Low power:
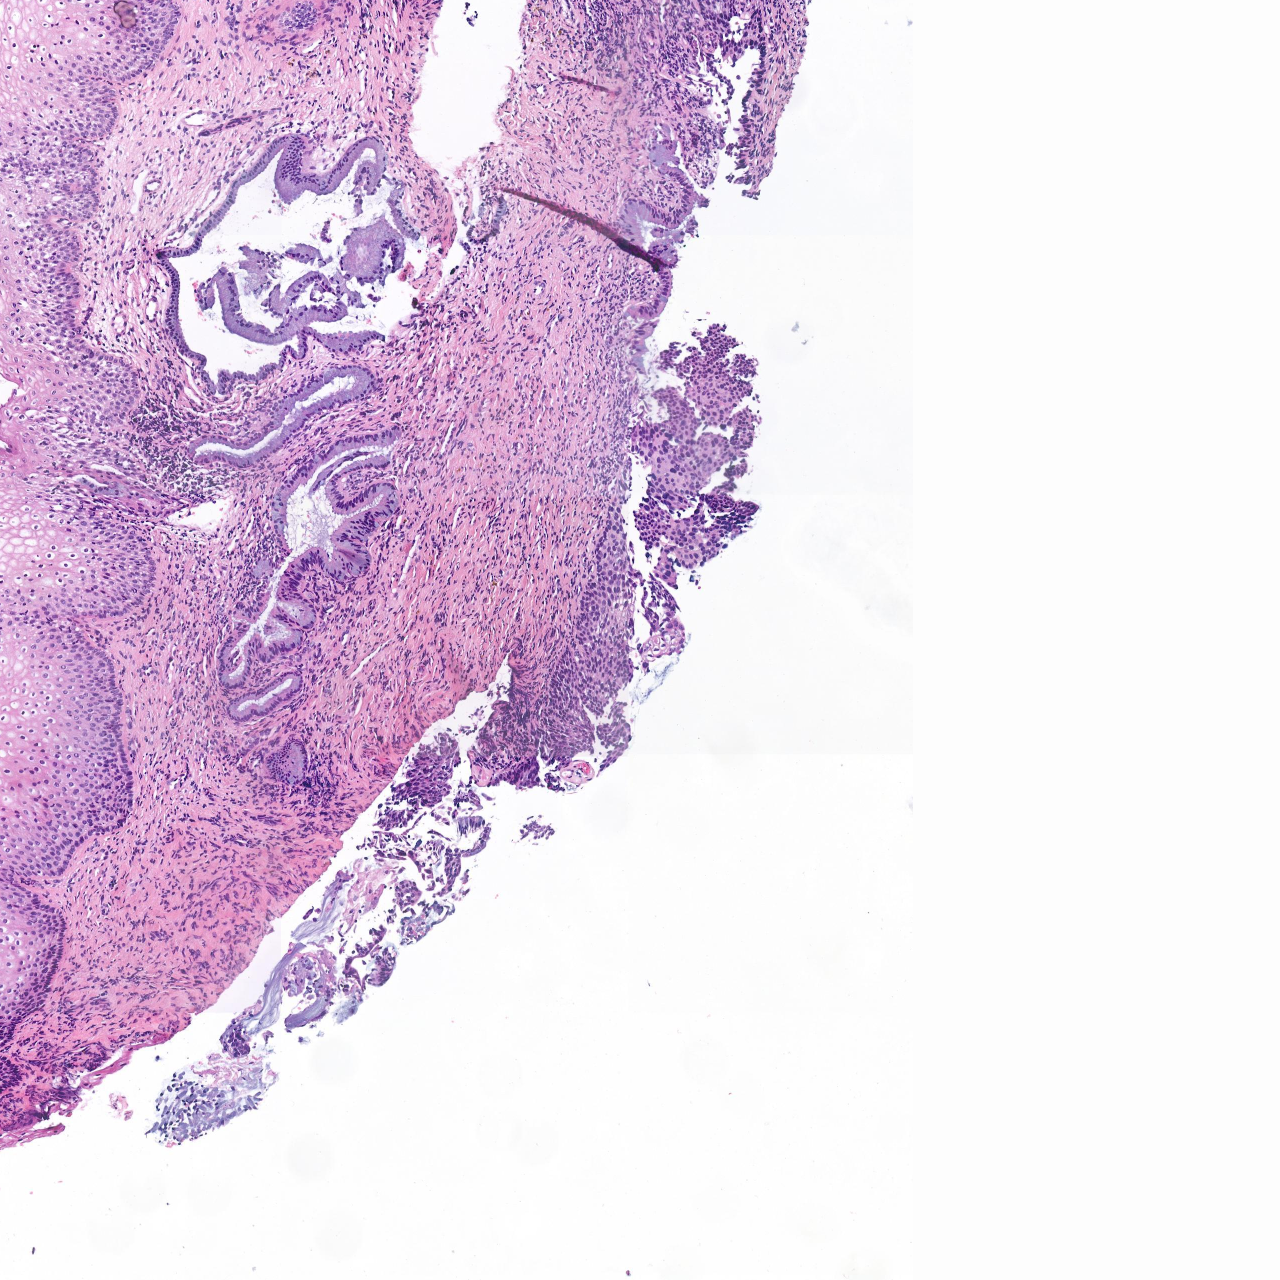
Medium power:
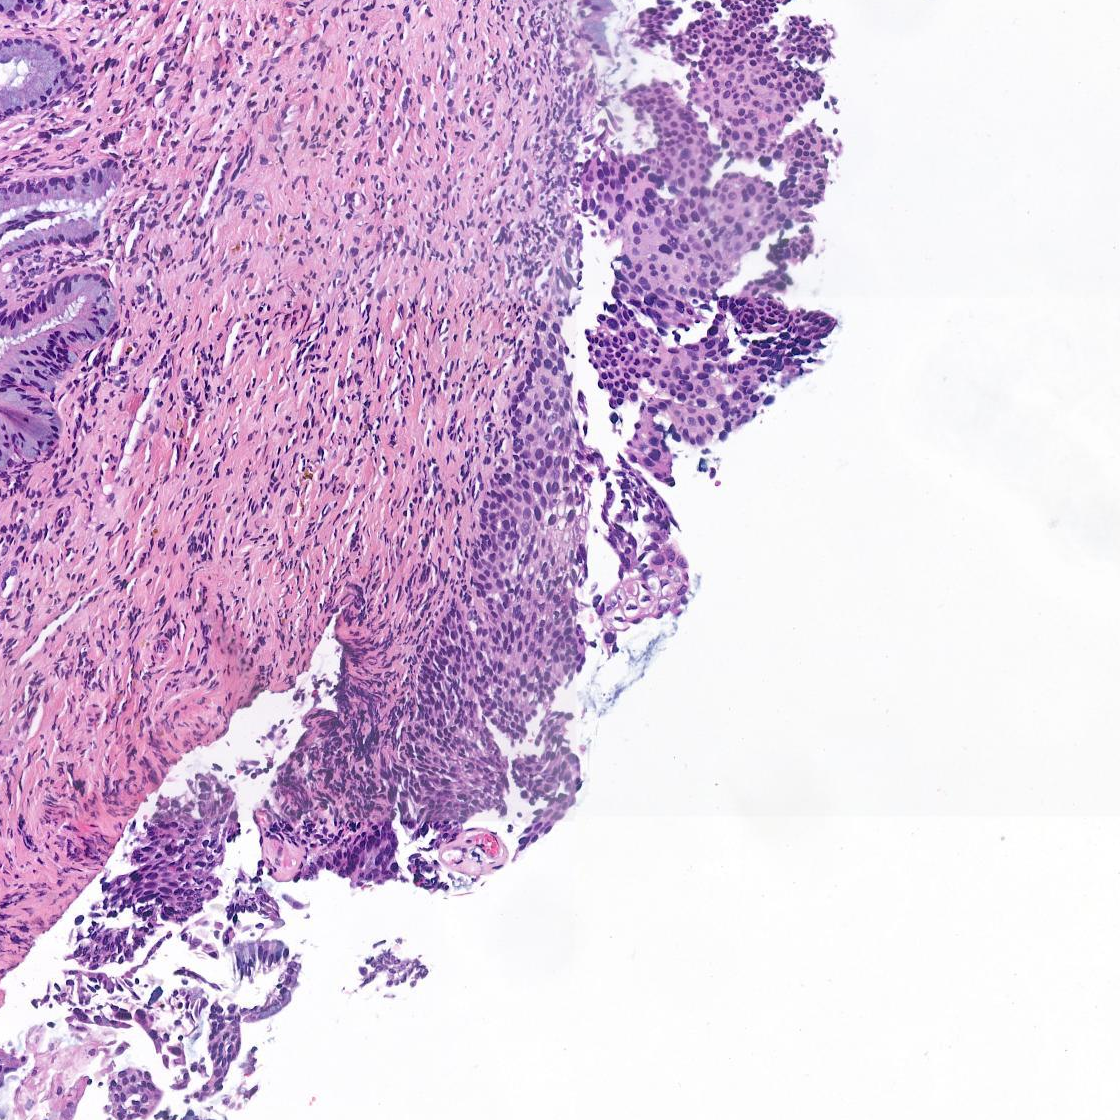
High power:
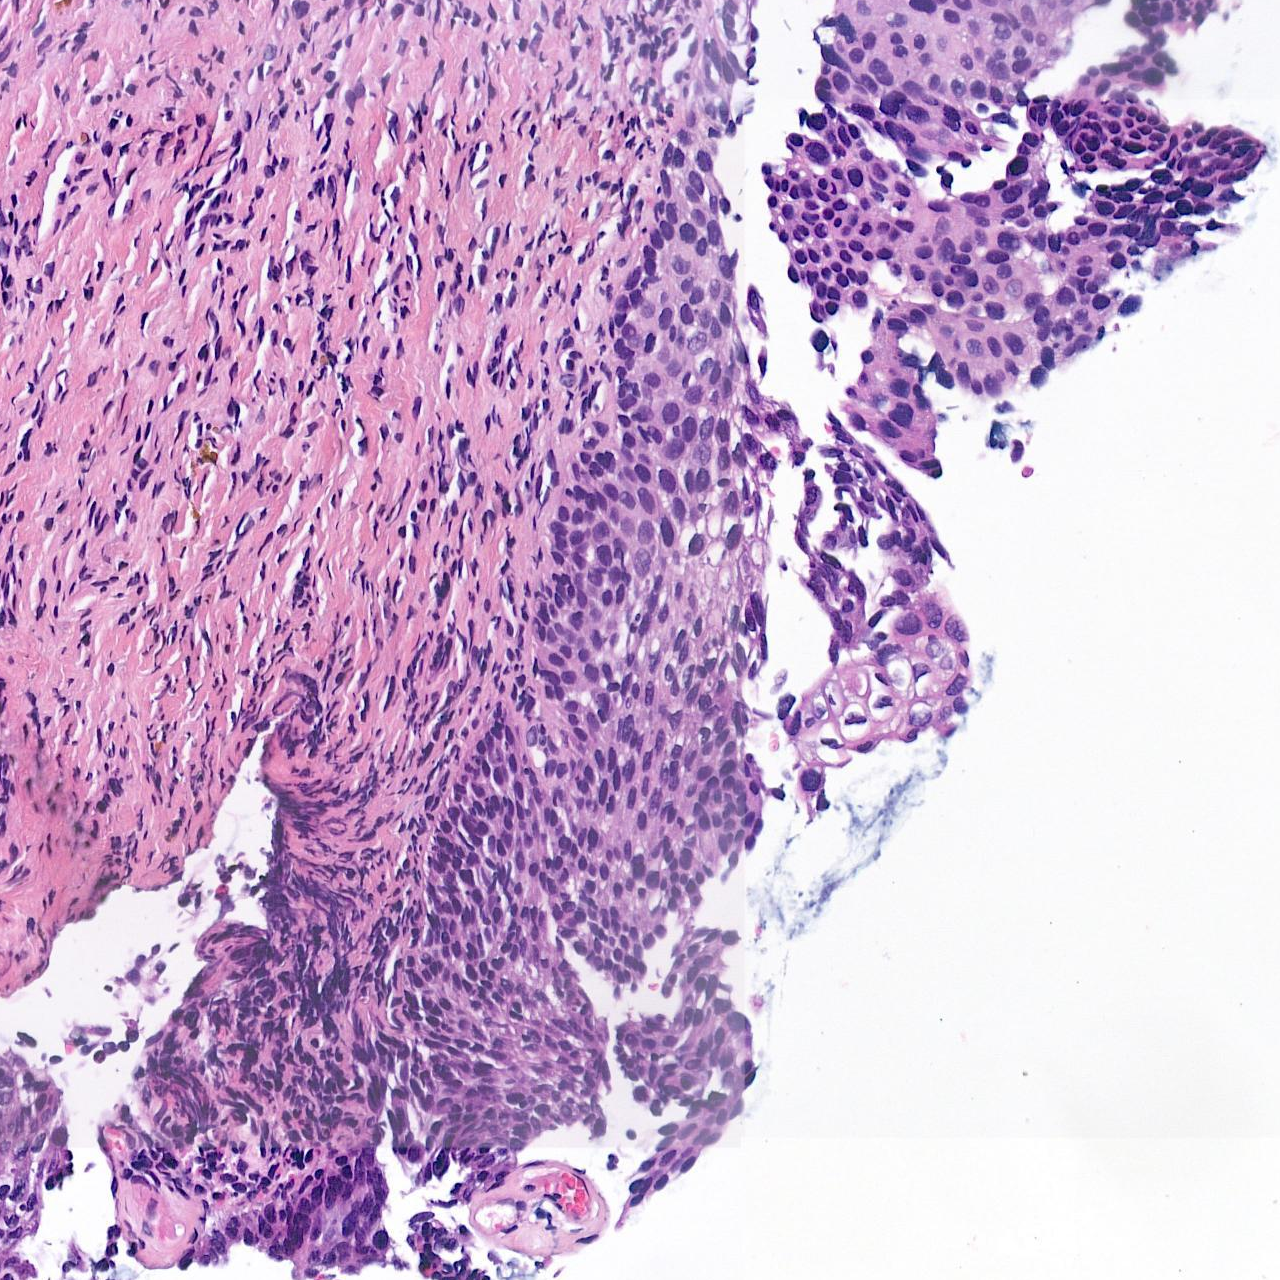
Cervical biopsy.
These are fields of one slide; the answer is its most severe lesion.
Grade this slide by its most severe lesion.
Slide grade: HSIL (high-grade squamous intraepithelial lesion).